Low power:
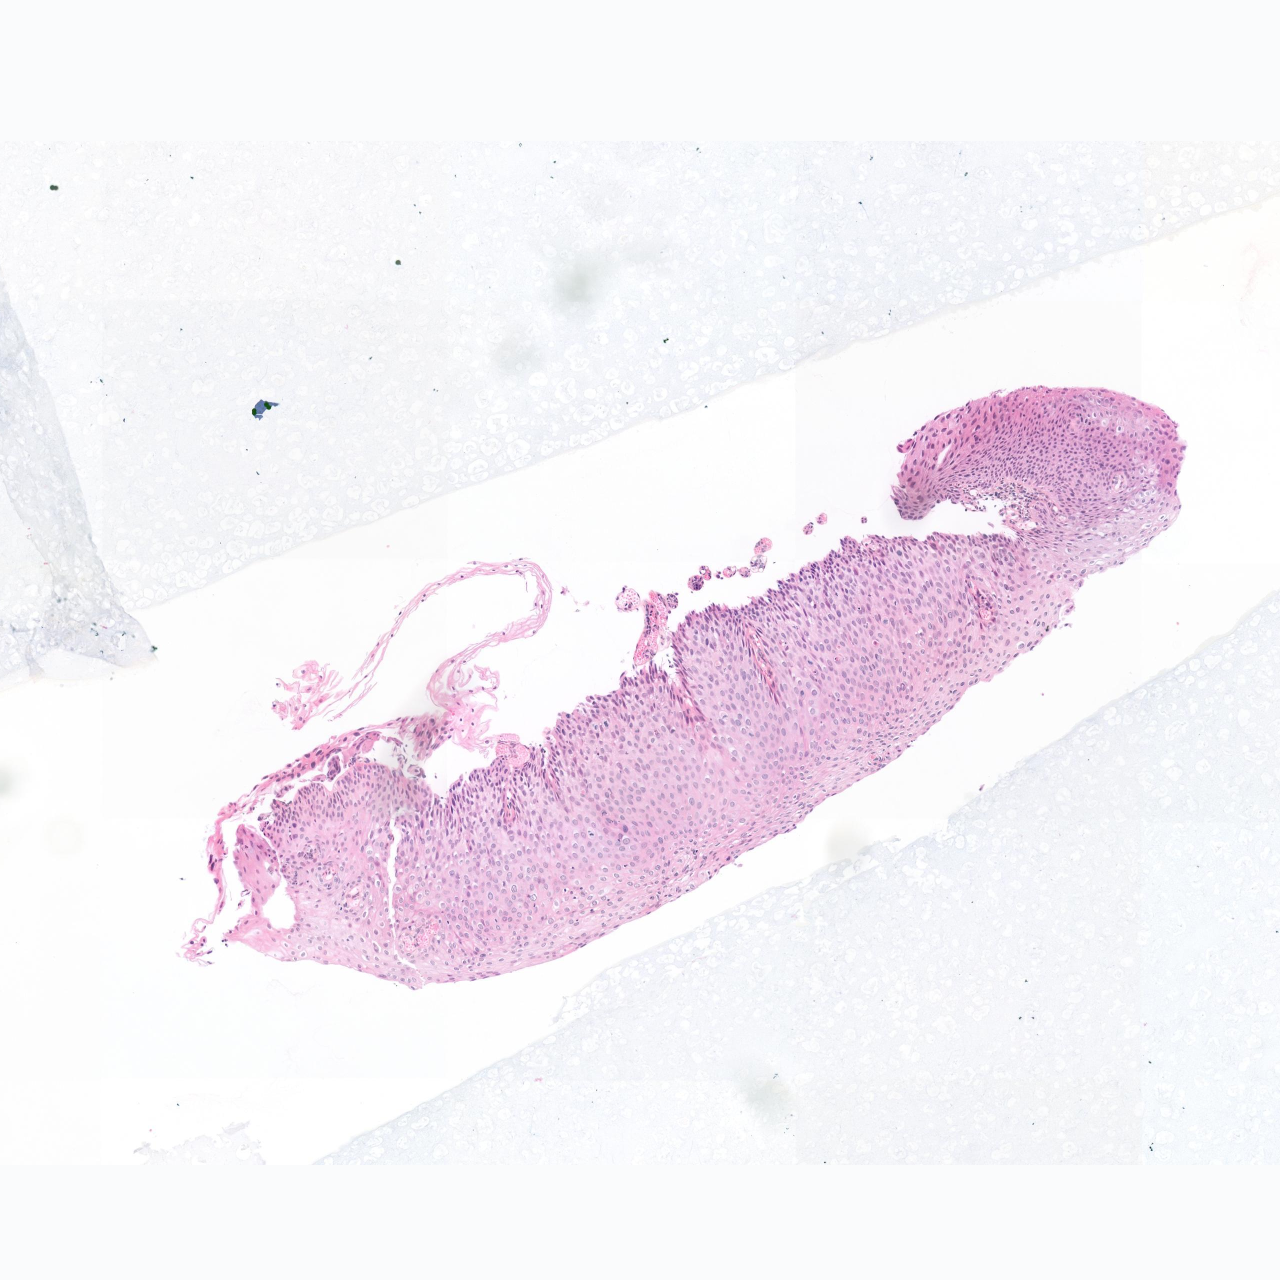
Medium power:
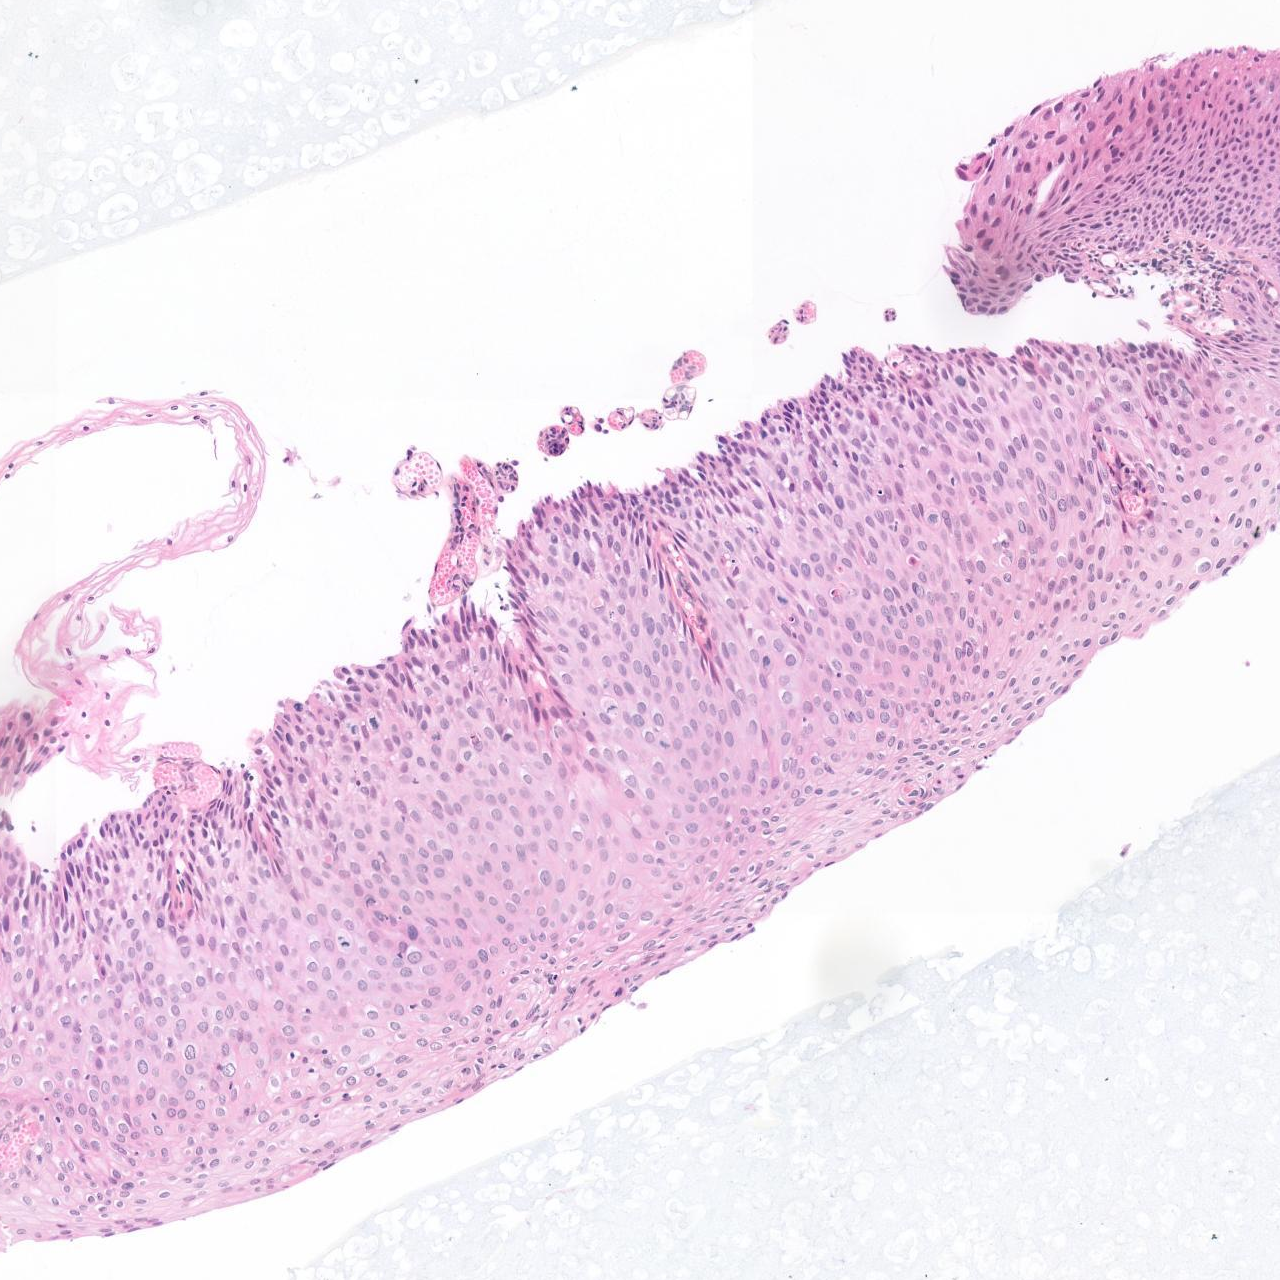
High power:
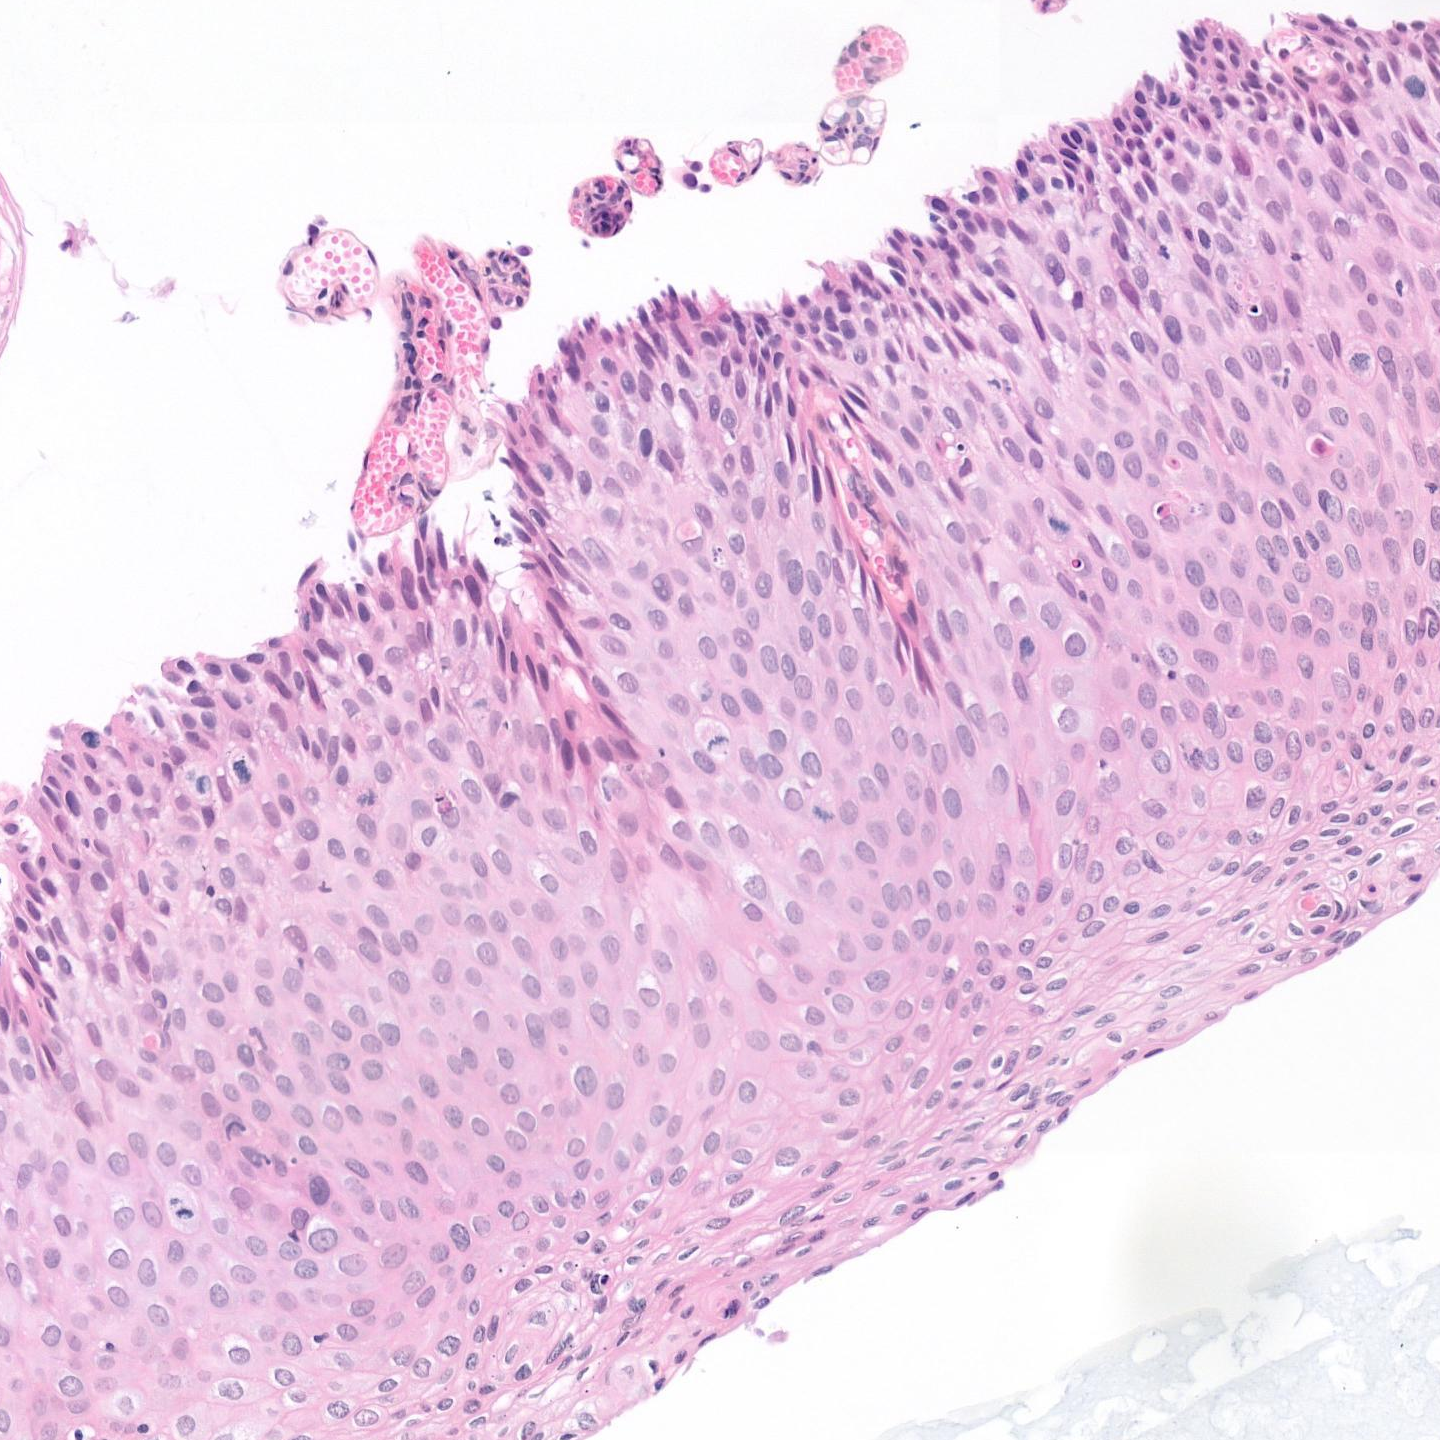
Cervical biopsy.
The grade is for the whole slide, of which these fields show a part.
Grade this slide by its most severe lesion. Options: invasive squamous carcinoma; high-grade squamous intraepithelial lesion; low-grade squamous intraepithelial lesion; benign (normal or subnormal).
High-grade squamous intraepithelial lesion.